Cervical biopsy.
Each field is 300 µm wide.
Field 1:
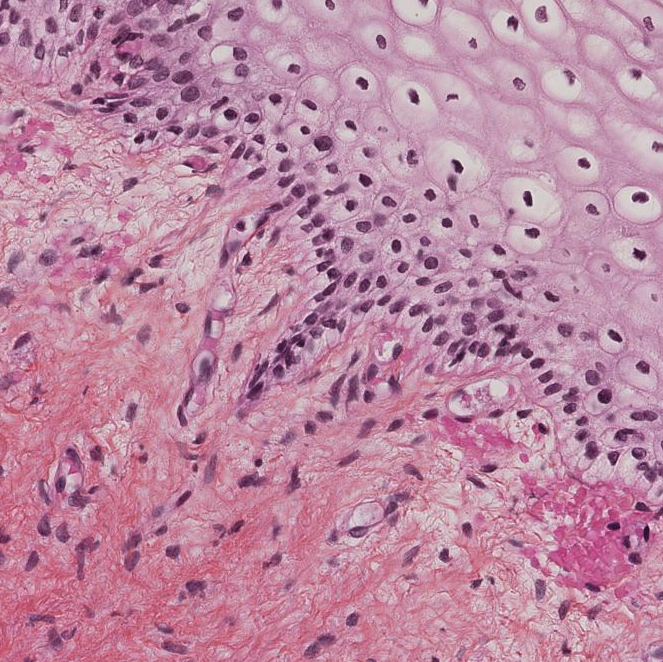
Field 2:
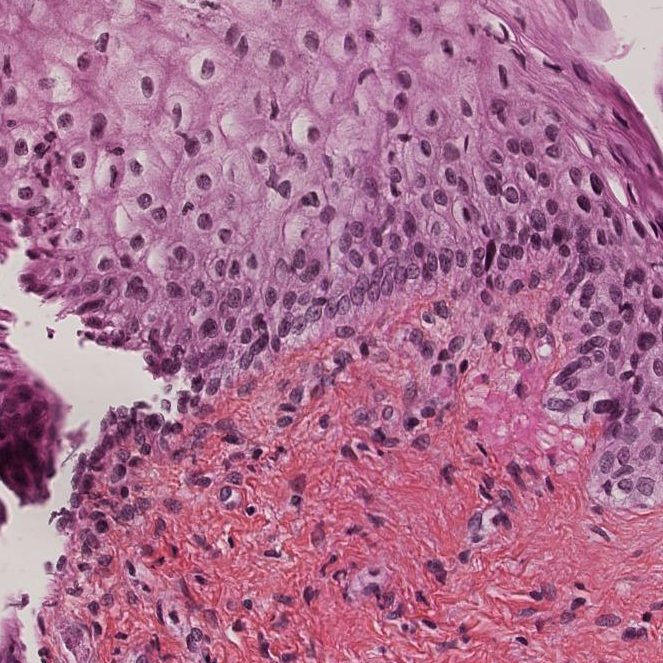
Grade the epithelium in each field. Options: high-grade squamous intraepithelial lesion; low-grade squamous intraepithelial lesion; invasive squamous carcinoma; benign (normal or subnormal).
Field 1: benign (normal or subnormal).
Field 2: benign (normal or subnormal).